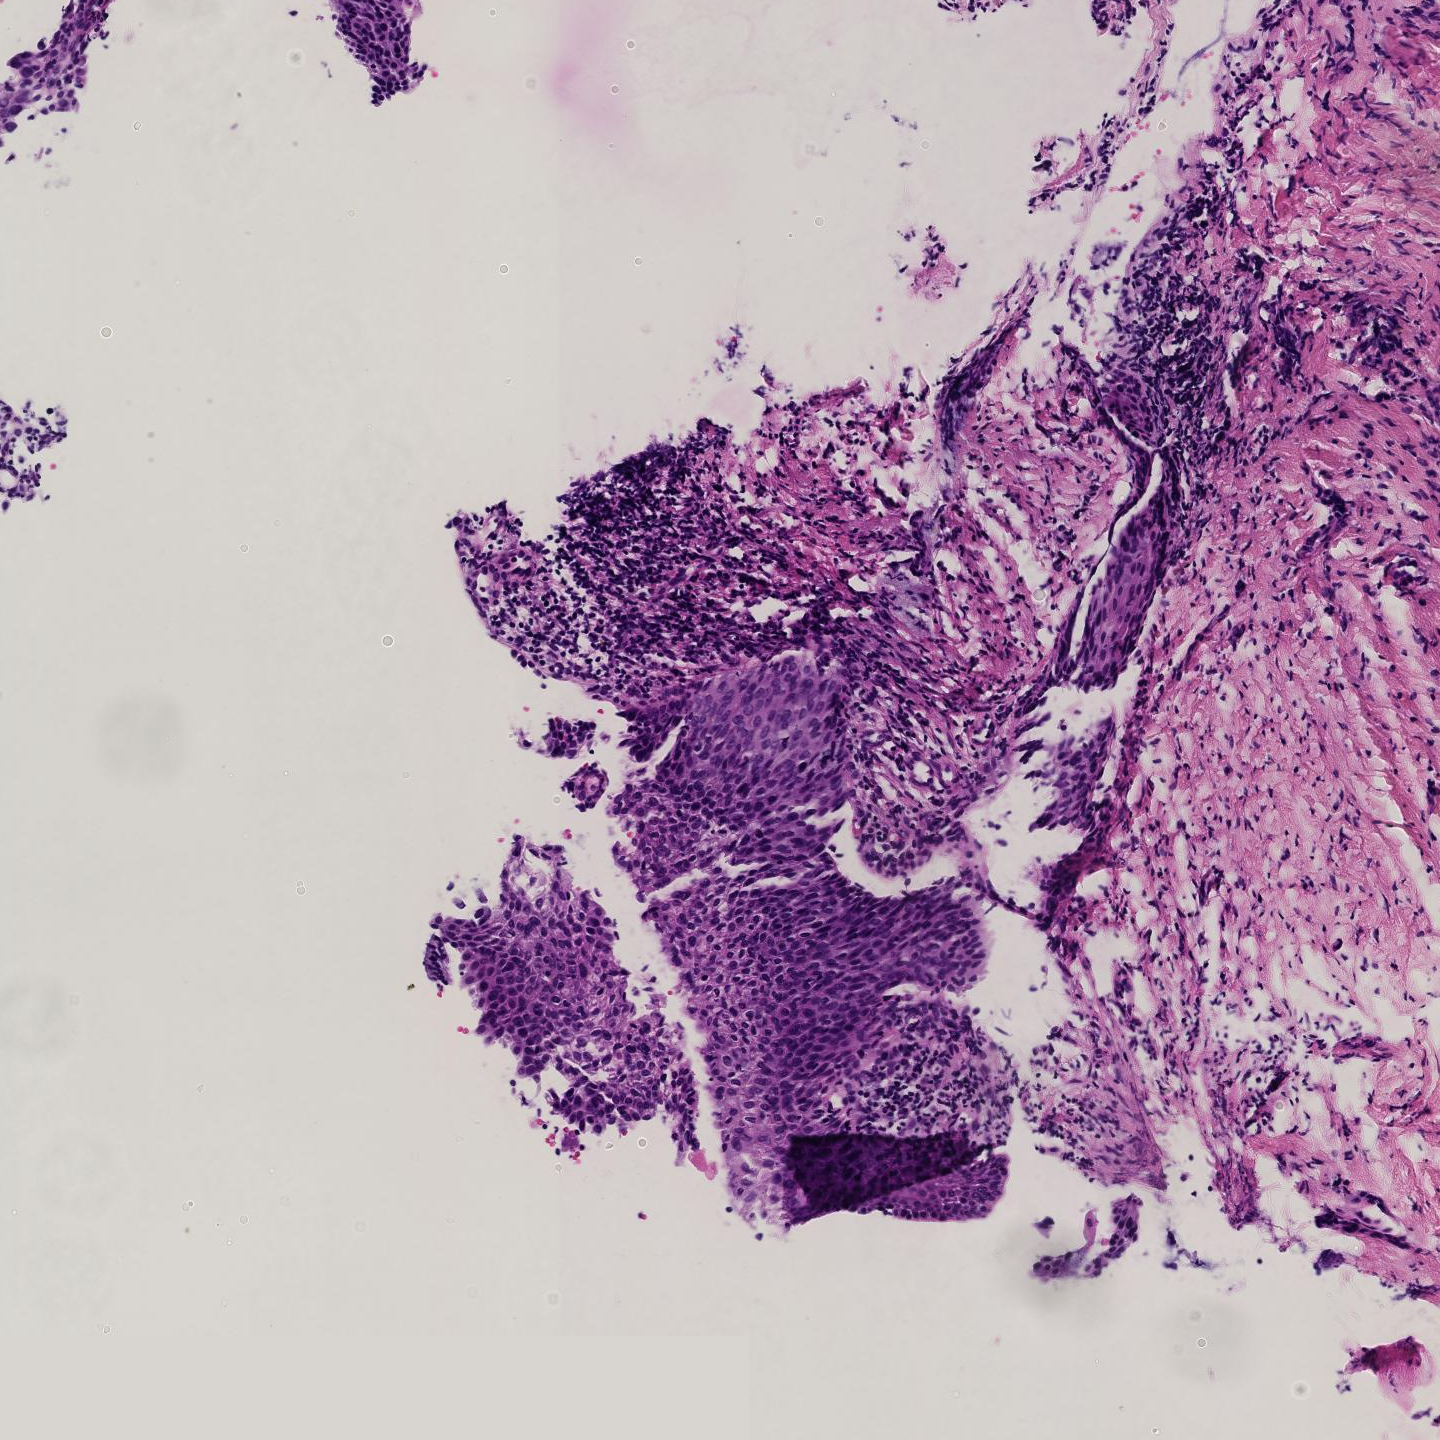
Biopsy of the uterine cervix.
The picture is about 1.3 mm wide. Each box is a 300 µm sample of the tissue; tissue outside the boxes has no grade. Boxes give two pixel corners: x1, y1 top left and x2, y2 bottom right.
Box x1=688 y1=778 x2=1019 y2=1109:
High-grade squamous intraepithelial lesion.